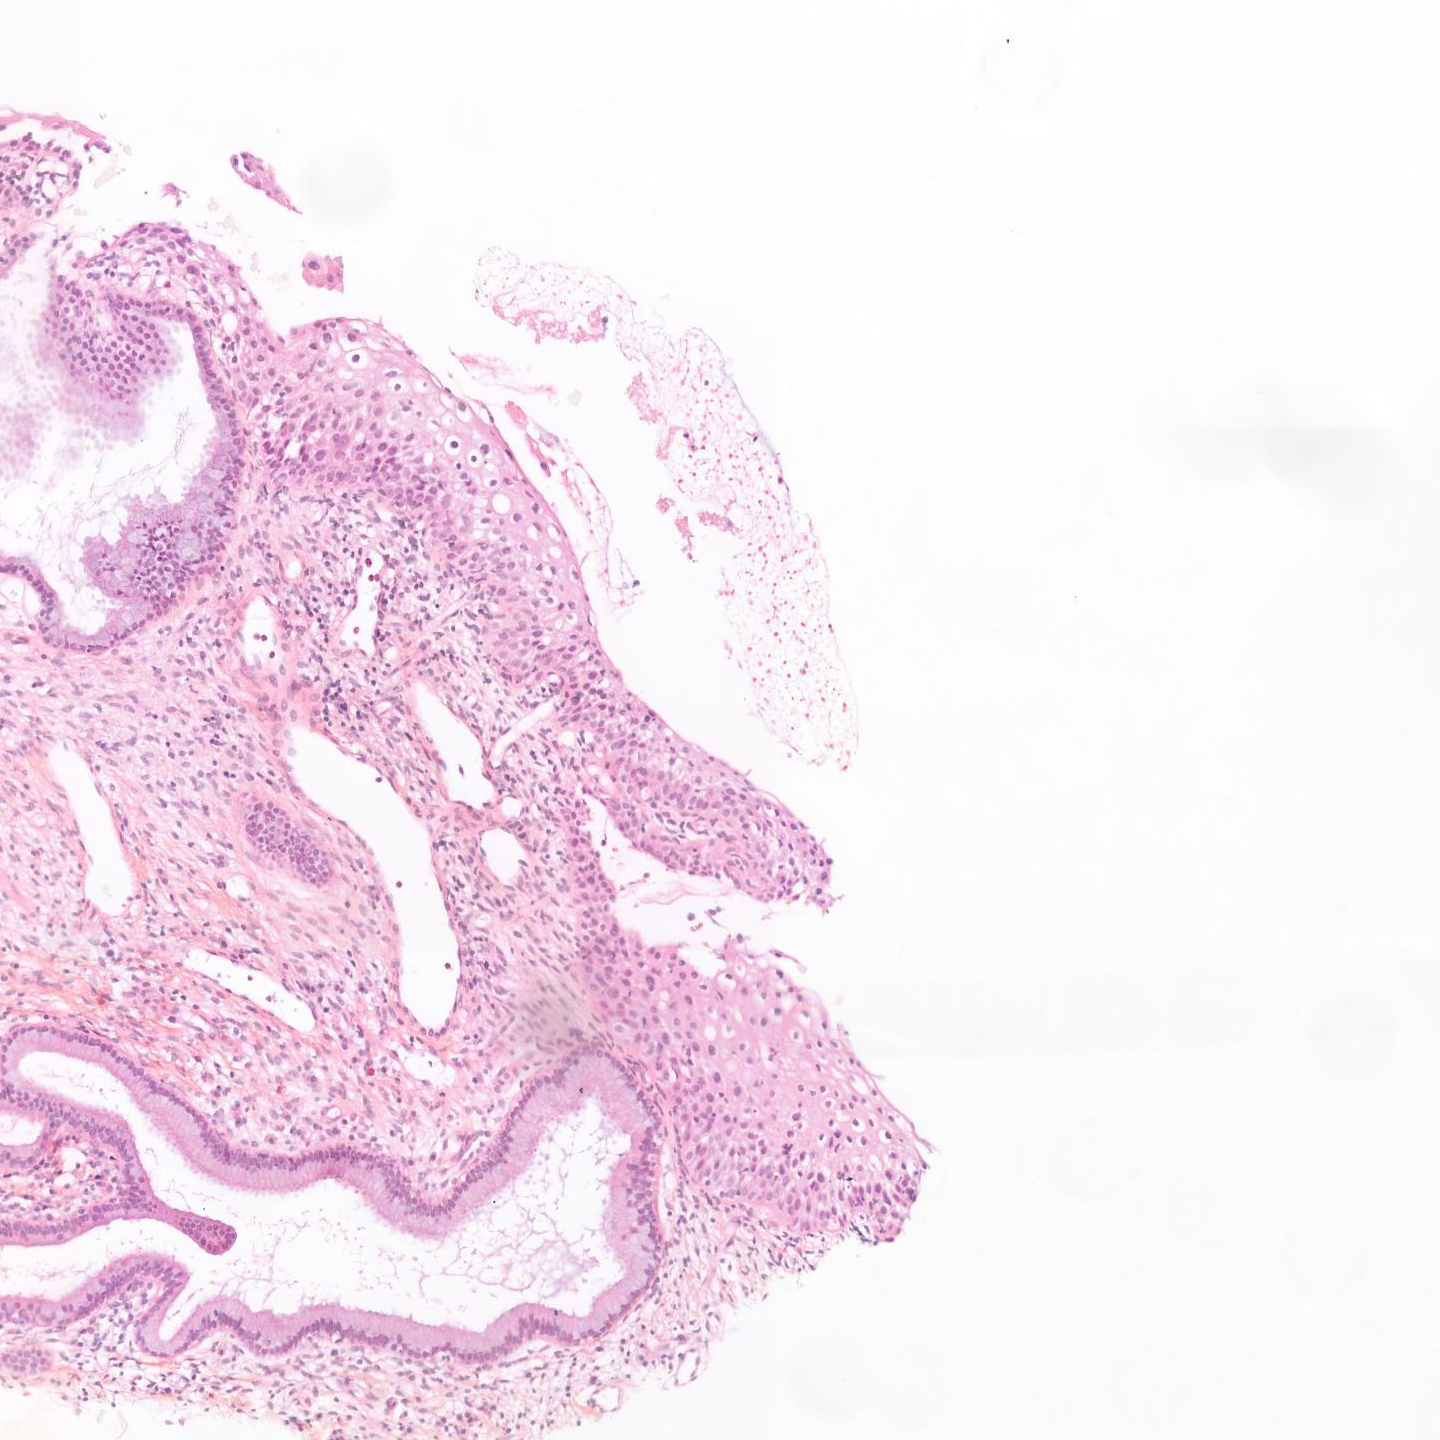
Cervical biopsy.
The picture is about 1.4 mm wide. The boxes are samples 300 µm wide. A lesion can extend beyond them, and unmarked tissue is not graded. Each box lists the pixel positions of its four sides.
Benign: left=153, top=225, right=463, bottom=534; left=411, top=535, right=720, bottom=844; left=654, top=946, right=963, bottom=1255